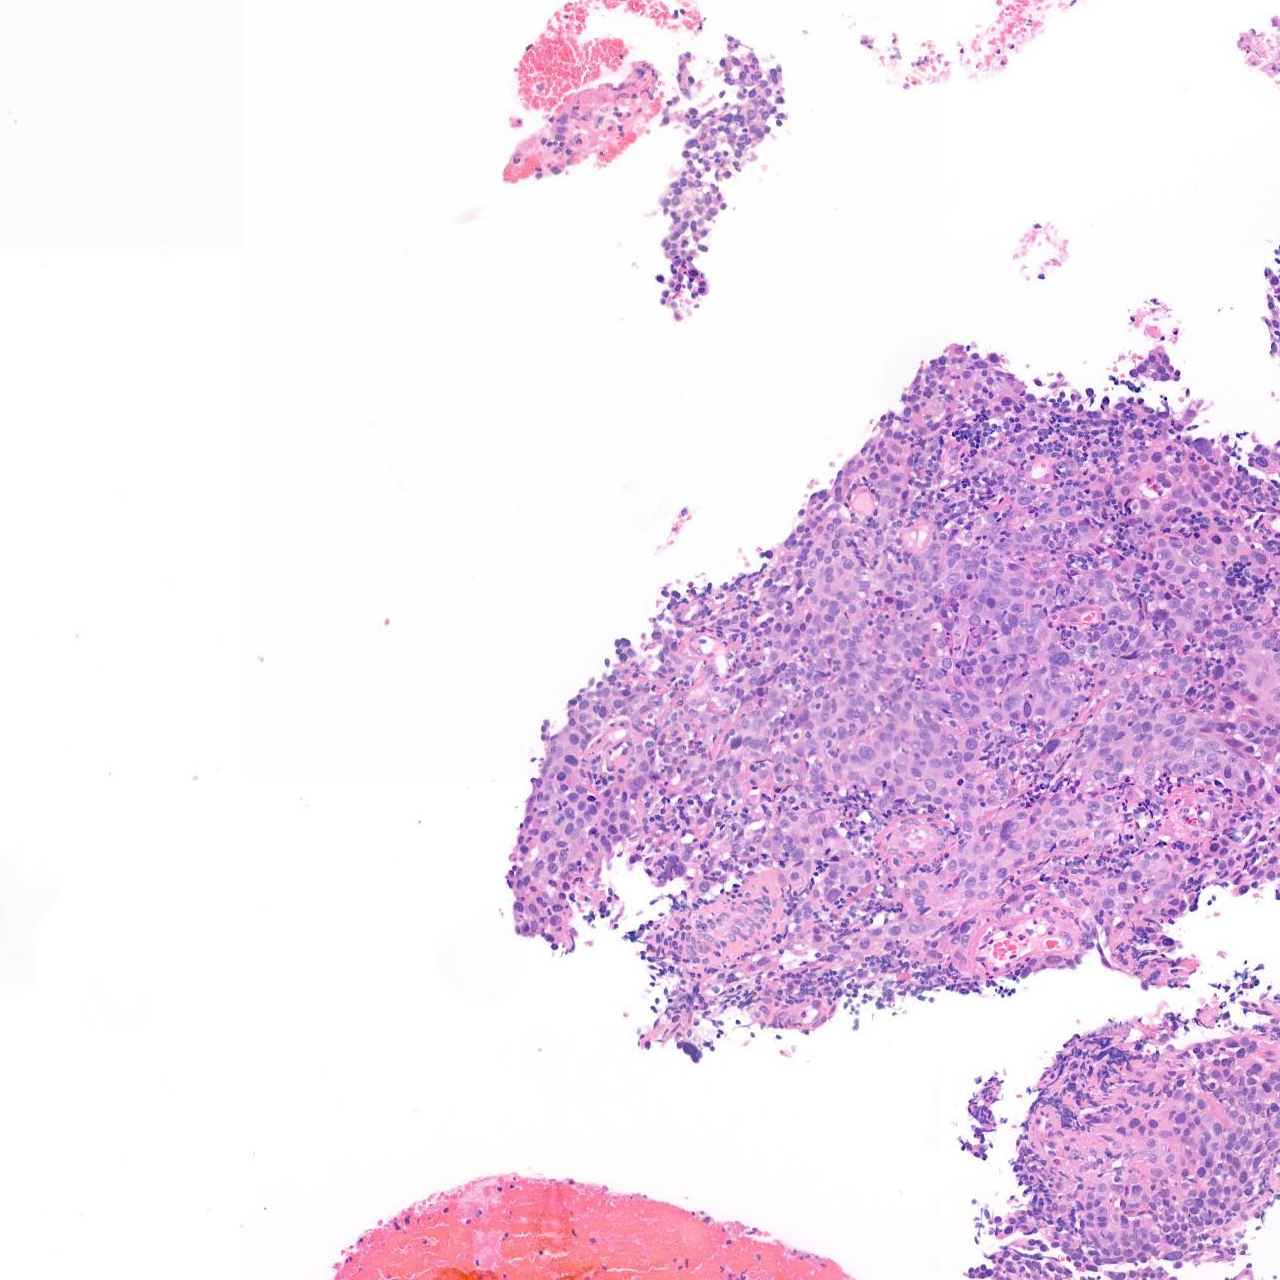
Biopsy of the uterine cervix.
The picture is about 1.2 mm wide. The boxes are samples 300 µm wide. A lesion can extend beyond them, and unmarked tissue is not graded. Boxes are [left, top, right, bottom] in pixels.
Invasive cancer (squamous carcinoma): [1005, 536, 1280, 845]; [559, 626, 869, 935]